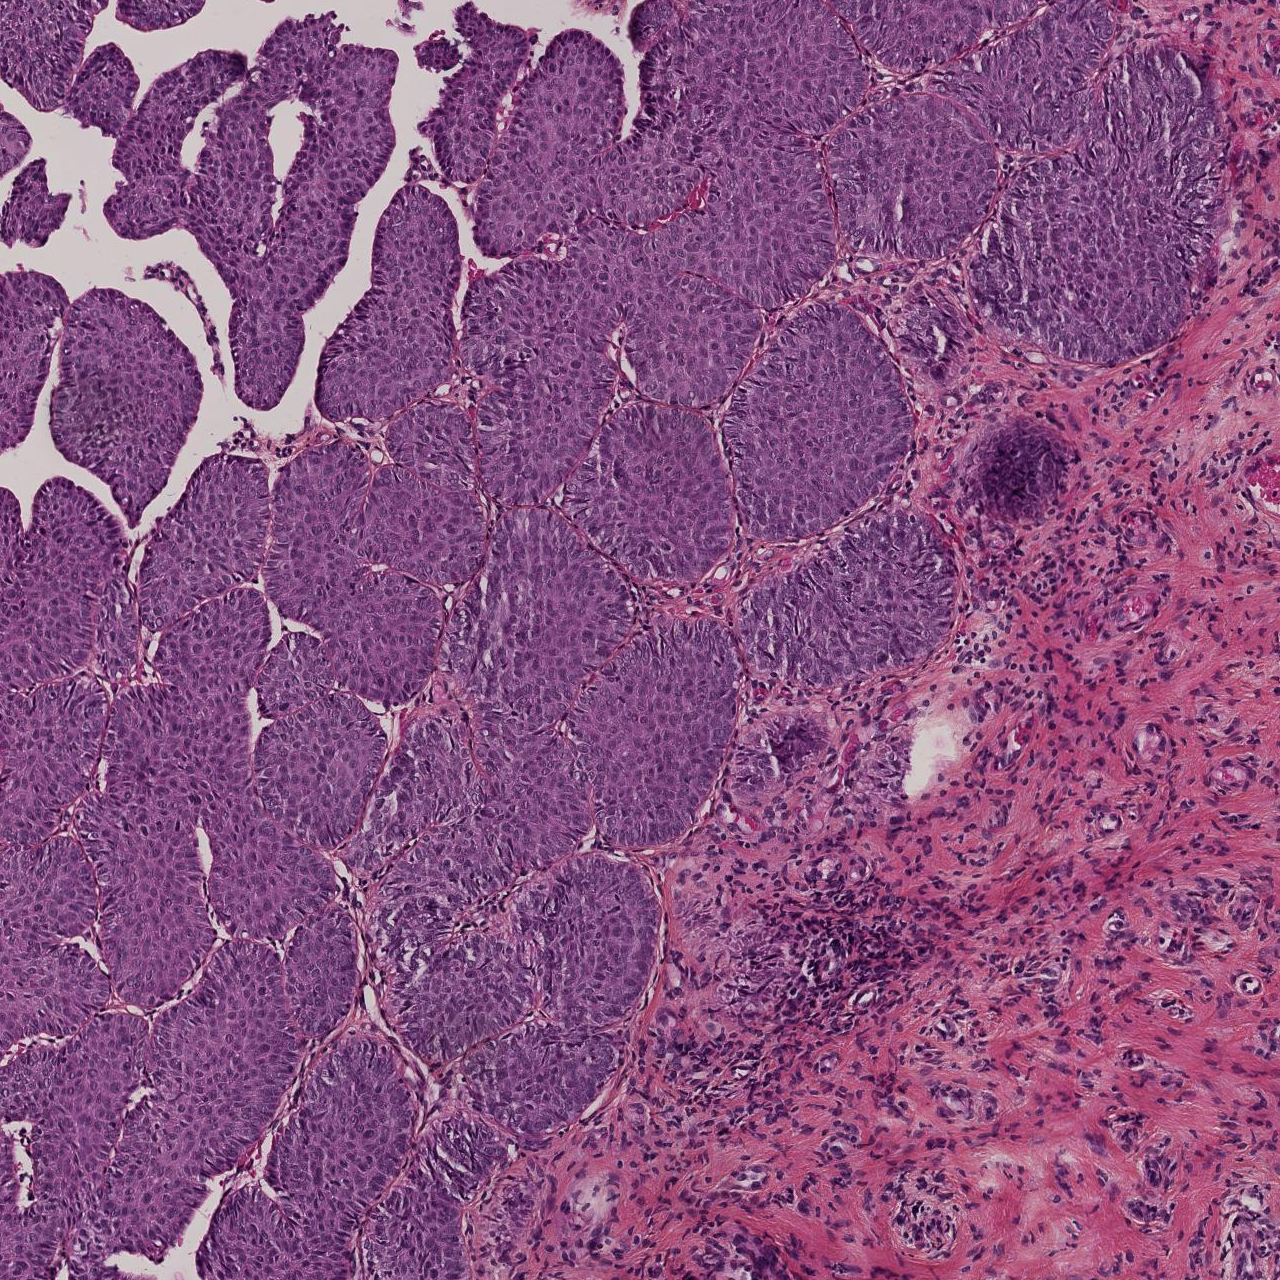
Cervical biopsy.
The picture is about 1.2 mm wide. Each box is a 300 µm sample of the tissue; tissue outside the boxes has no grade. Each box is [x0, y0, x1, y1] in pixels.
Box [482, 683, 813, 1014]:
HSIL (high-grade squamous intraepithelial lesion).
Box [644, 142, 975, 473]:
HSIL (high-grade squamous intraepithelial lesion).